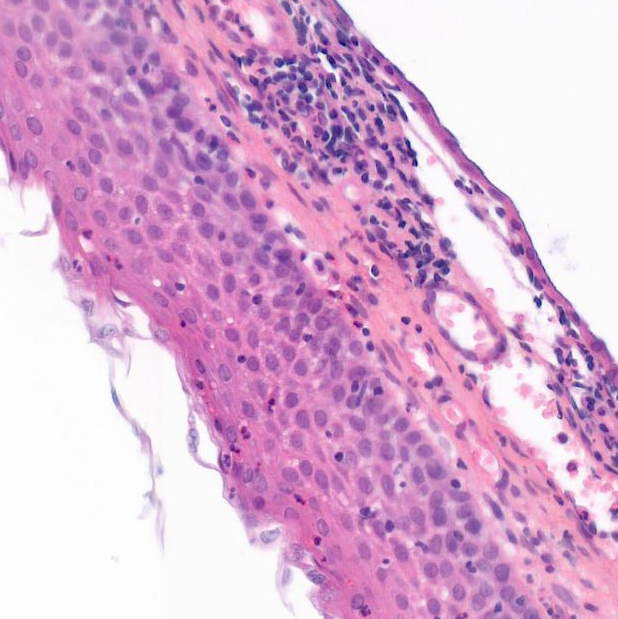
Biopsy of the uterine cervix.
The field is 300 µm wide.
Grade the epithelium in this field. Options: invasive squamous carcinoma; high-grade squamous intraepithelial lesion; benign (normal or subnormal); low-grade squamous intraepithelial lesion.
Benign (normal or subnormal).